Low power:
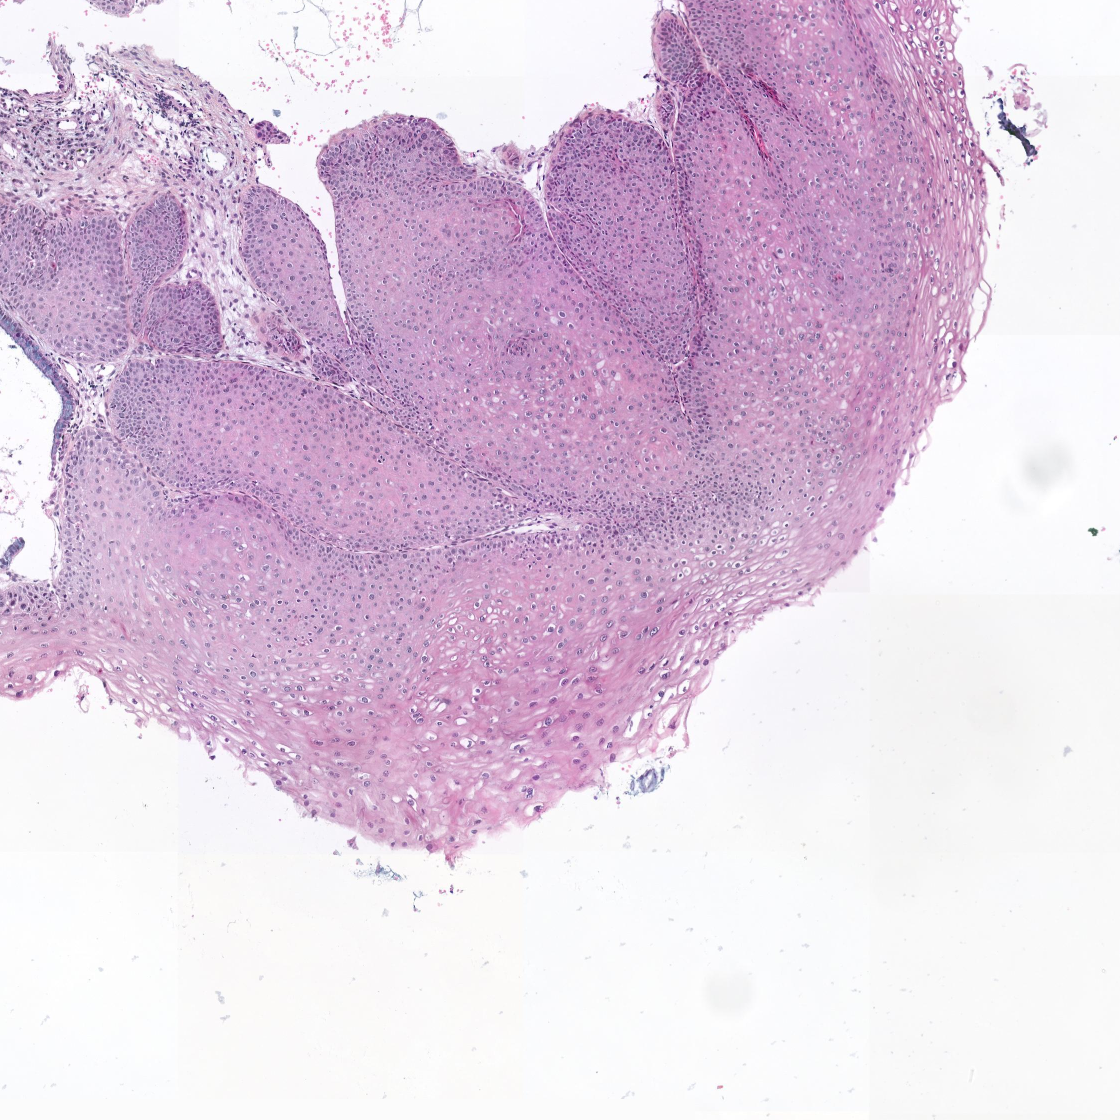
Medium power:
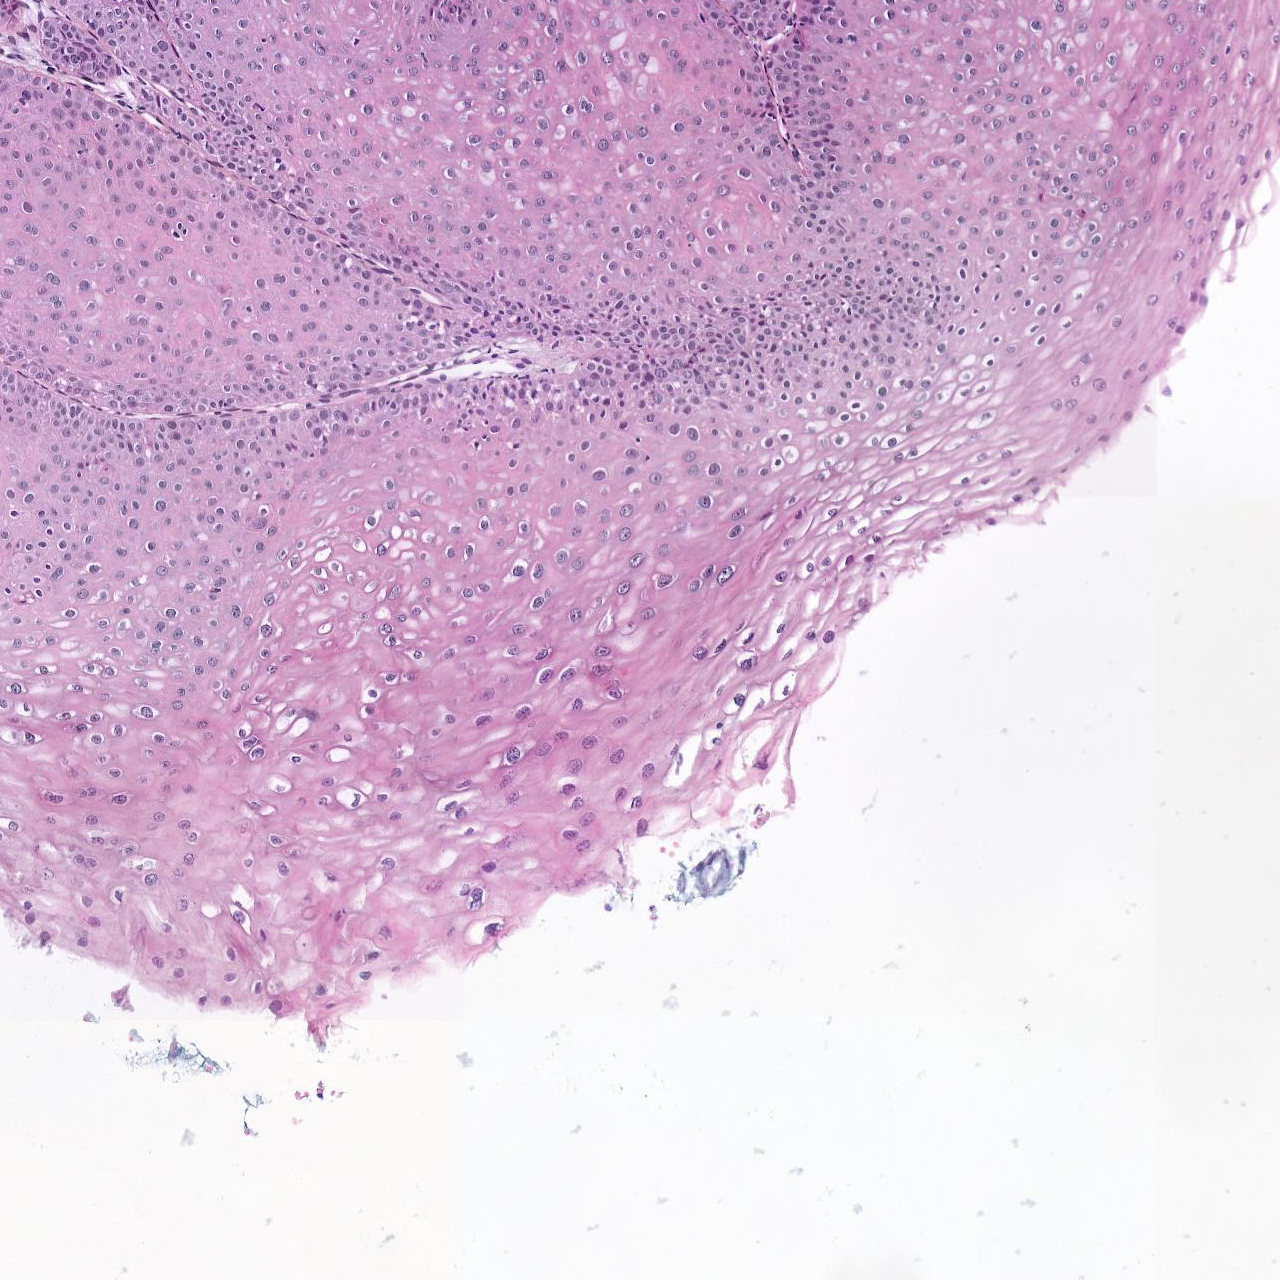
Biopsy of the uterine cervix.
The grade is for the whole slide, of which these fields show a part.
Most severe finding on the slide: LSIL (low-grade squamous intraepithelial lesion).